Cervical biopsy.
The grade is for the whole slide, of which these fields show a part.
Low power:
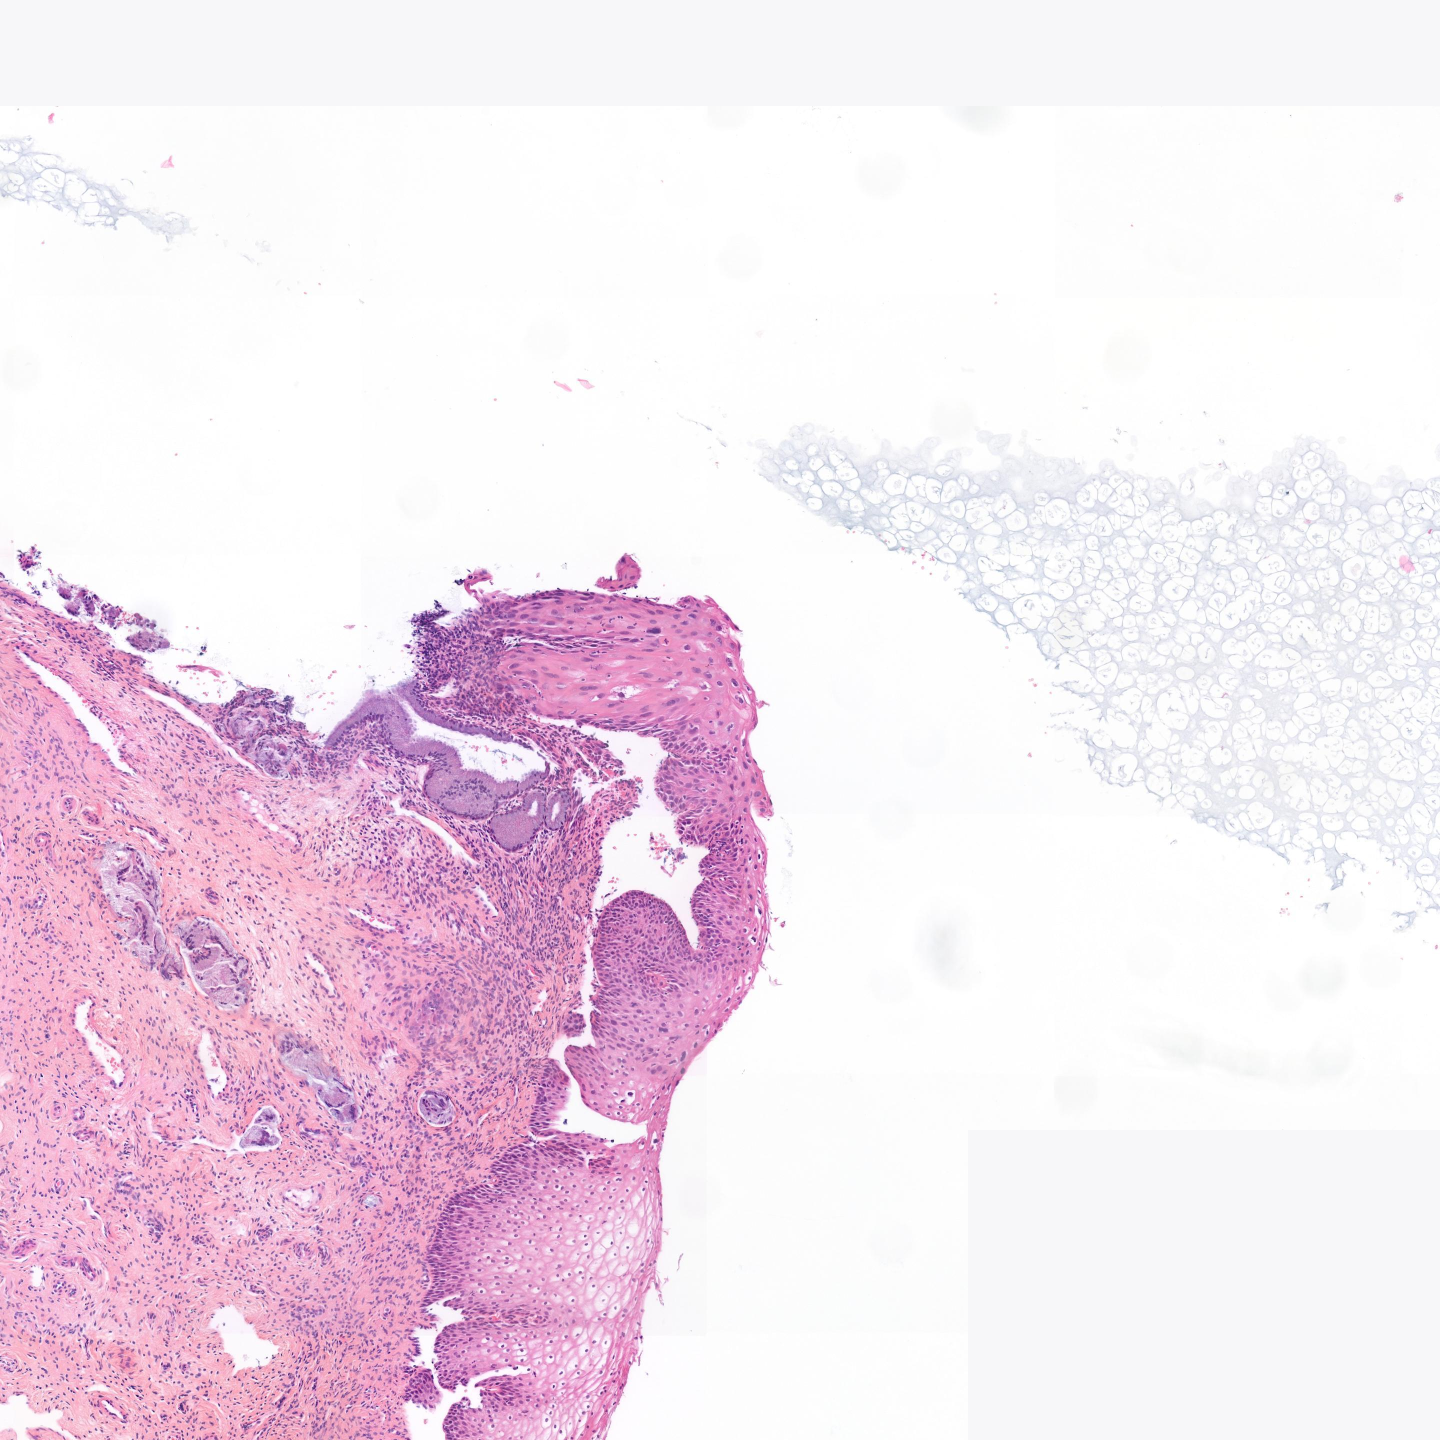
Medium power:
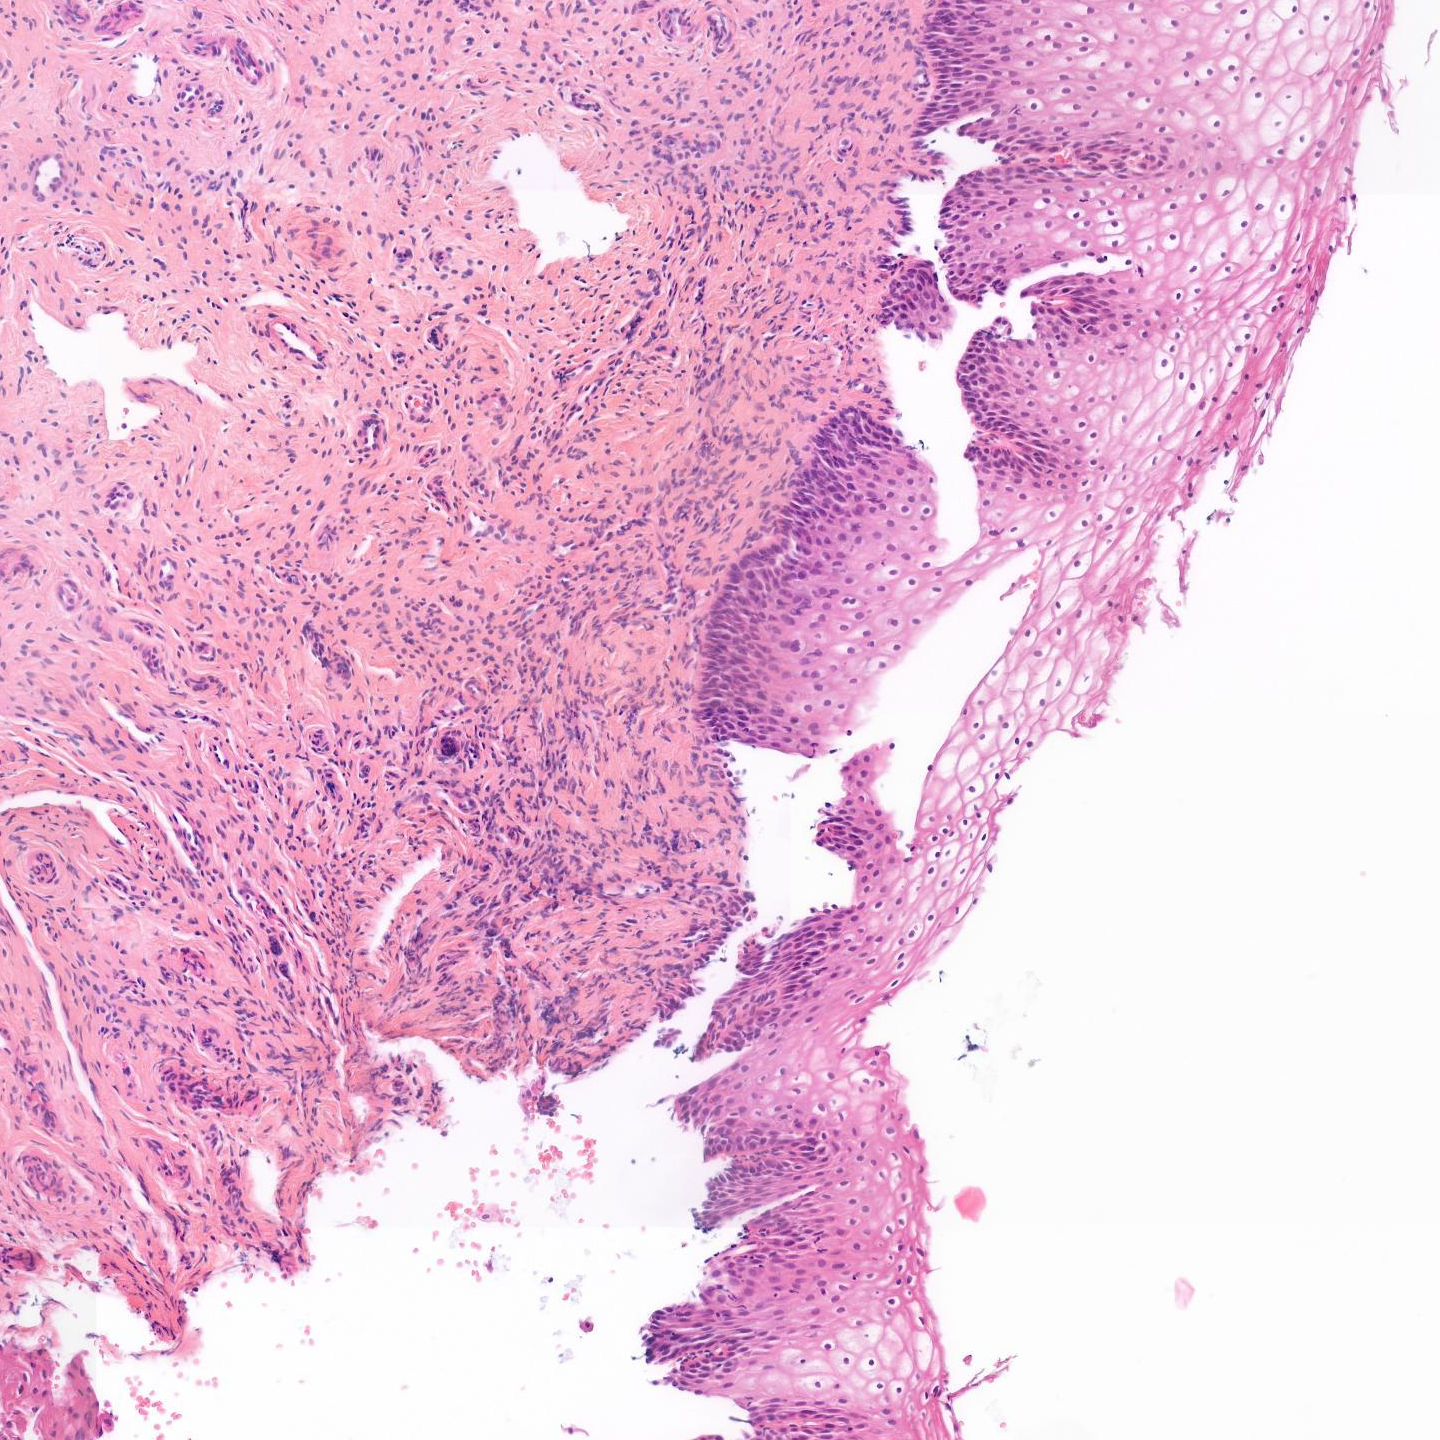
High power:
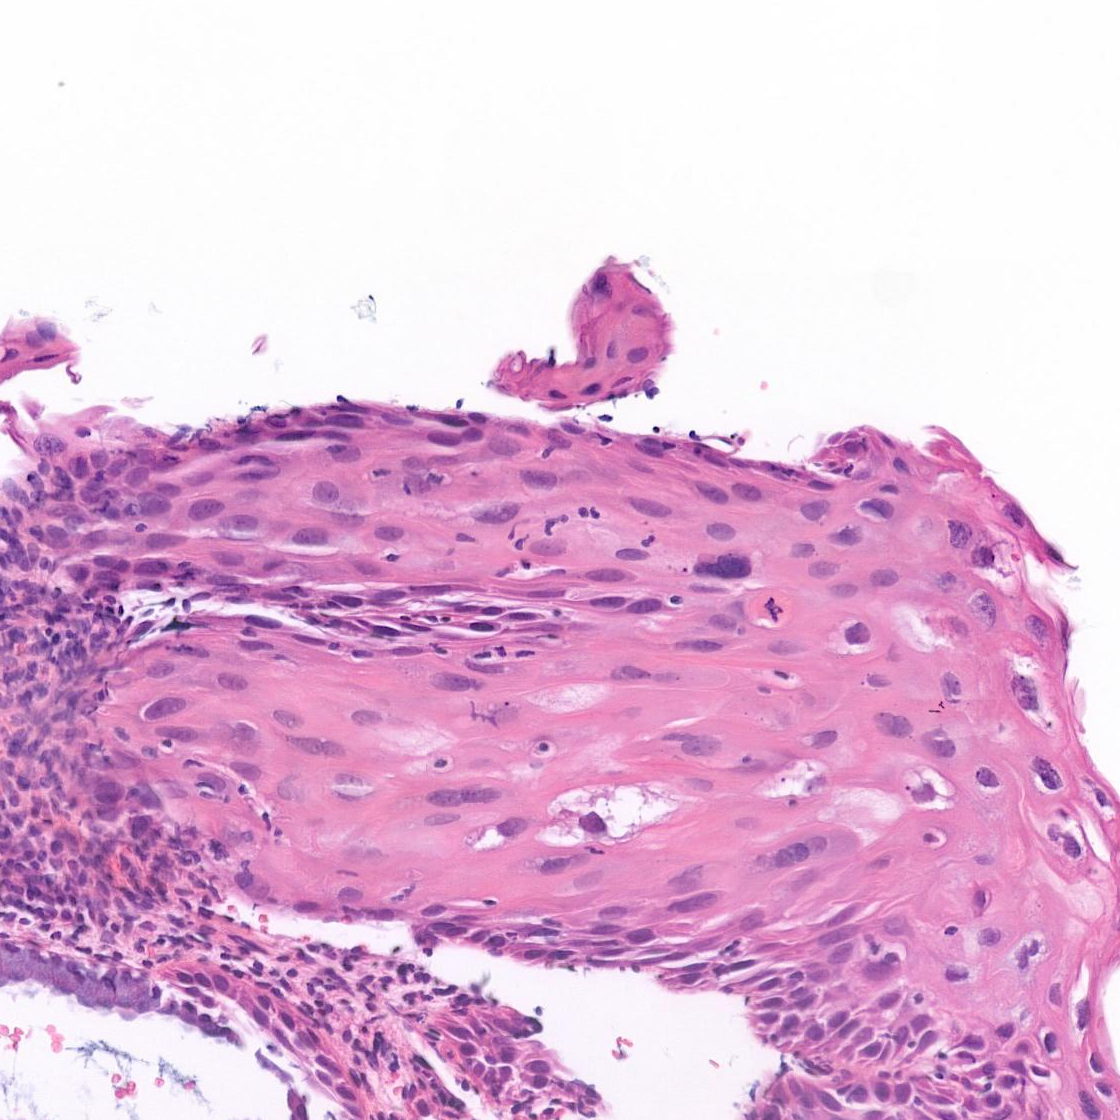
Slide grade: LSIL (low-grade squamous intraepithelial lesion).